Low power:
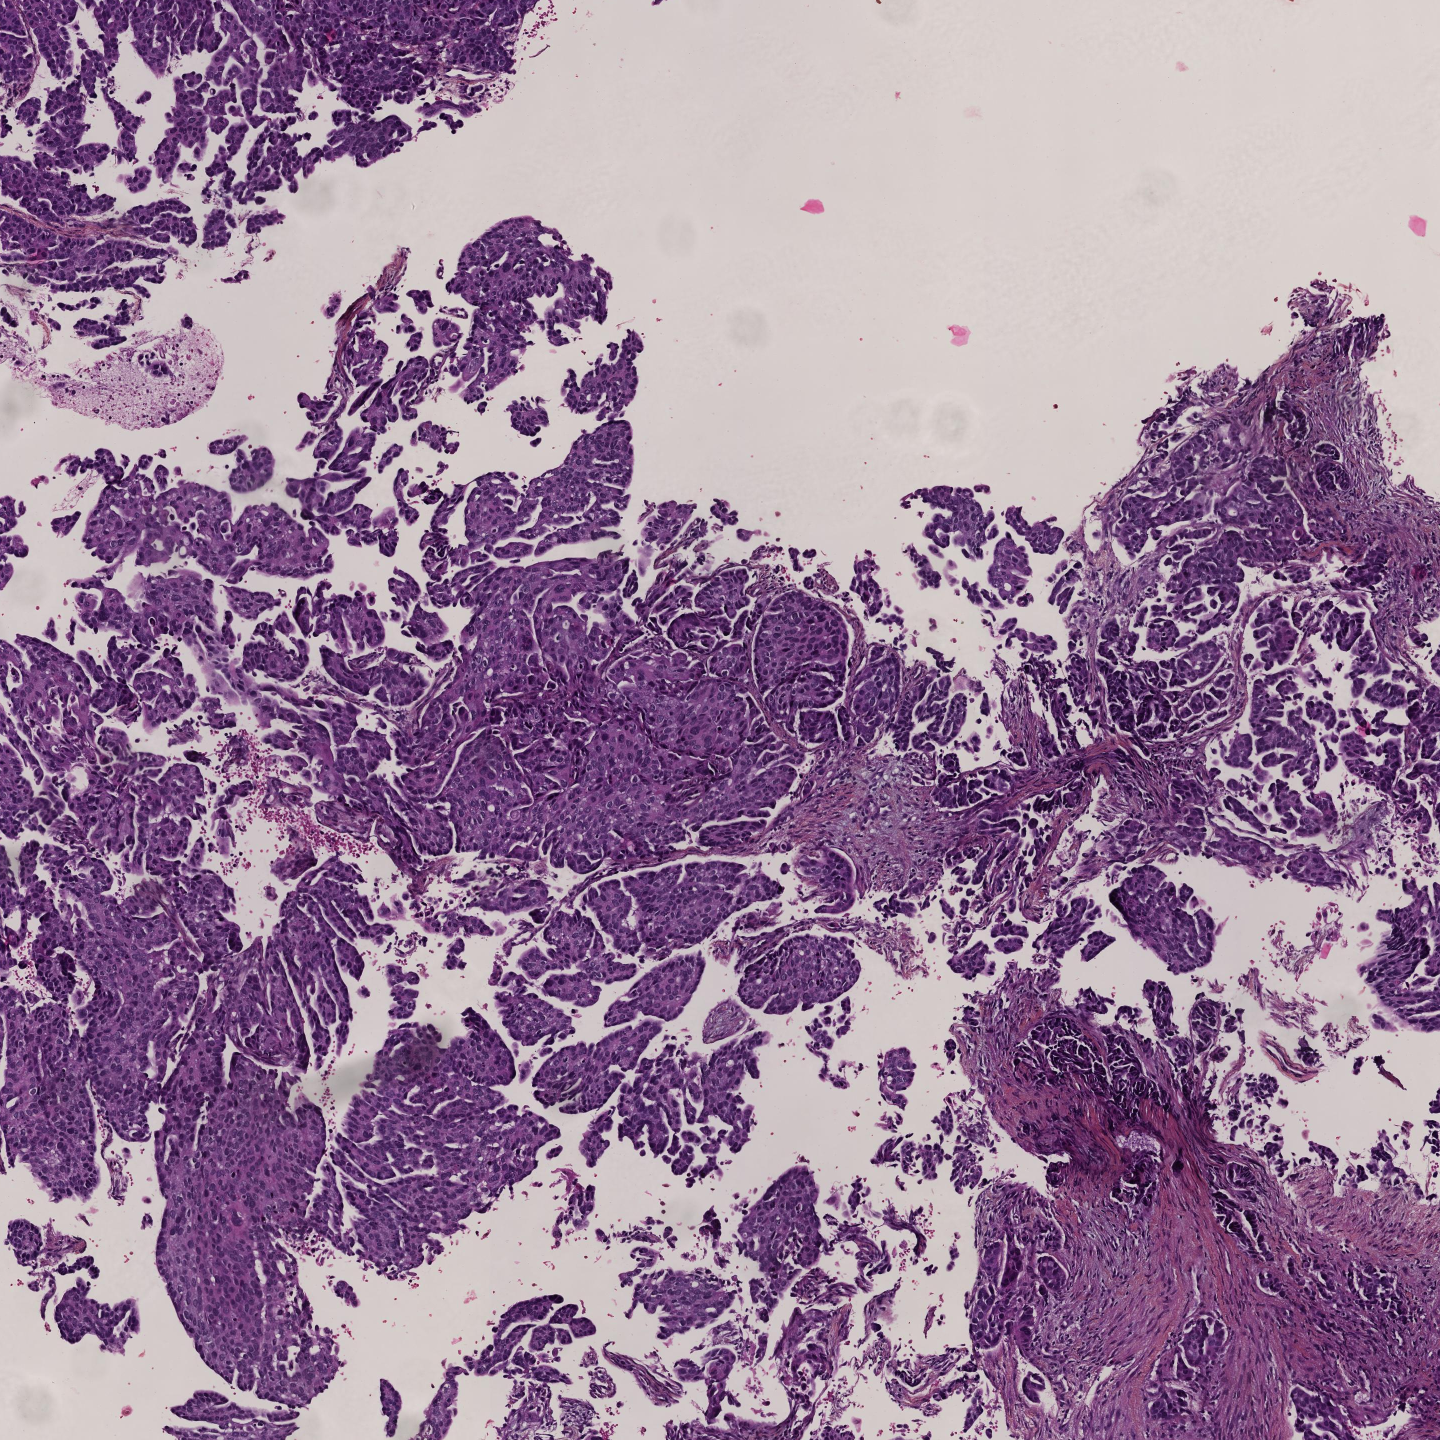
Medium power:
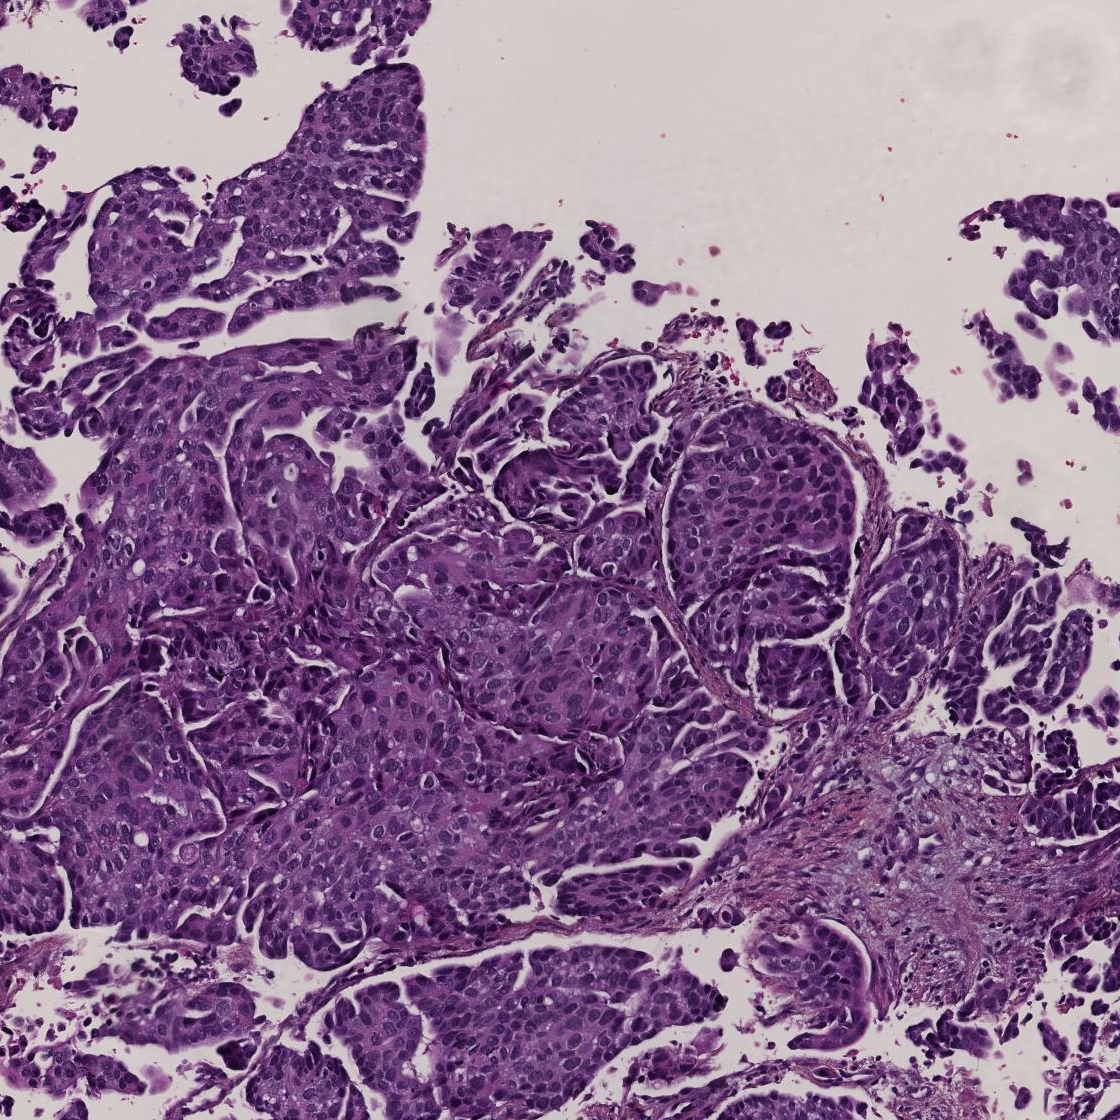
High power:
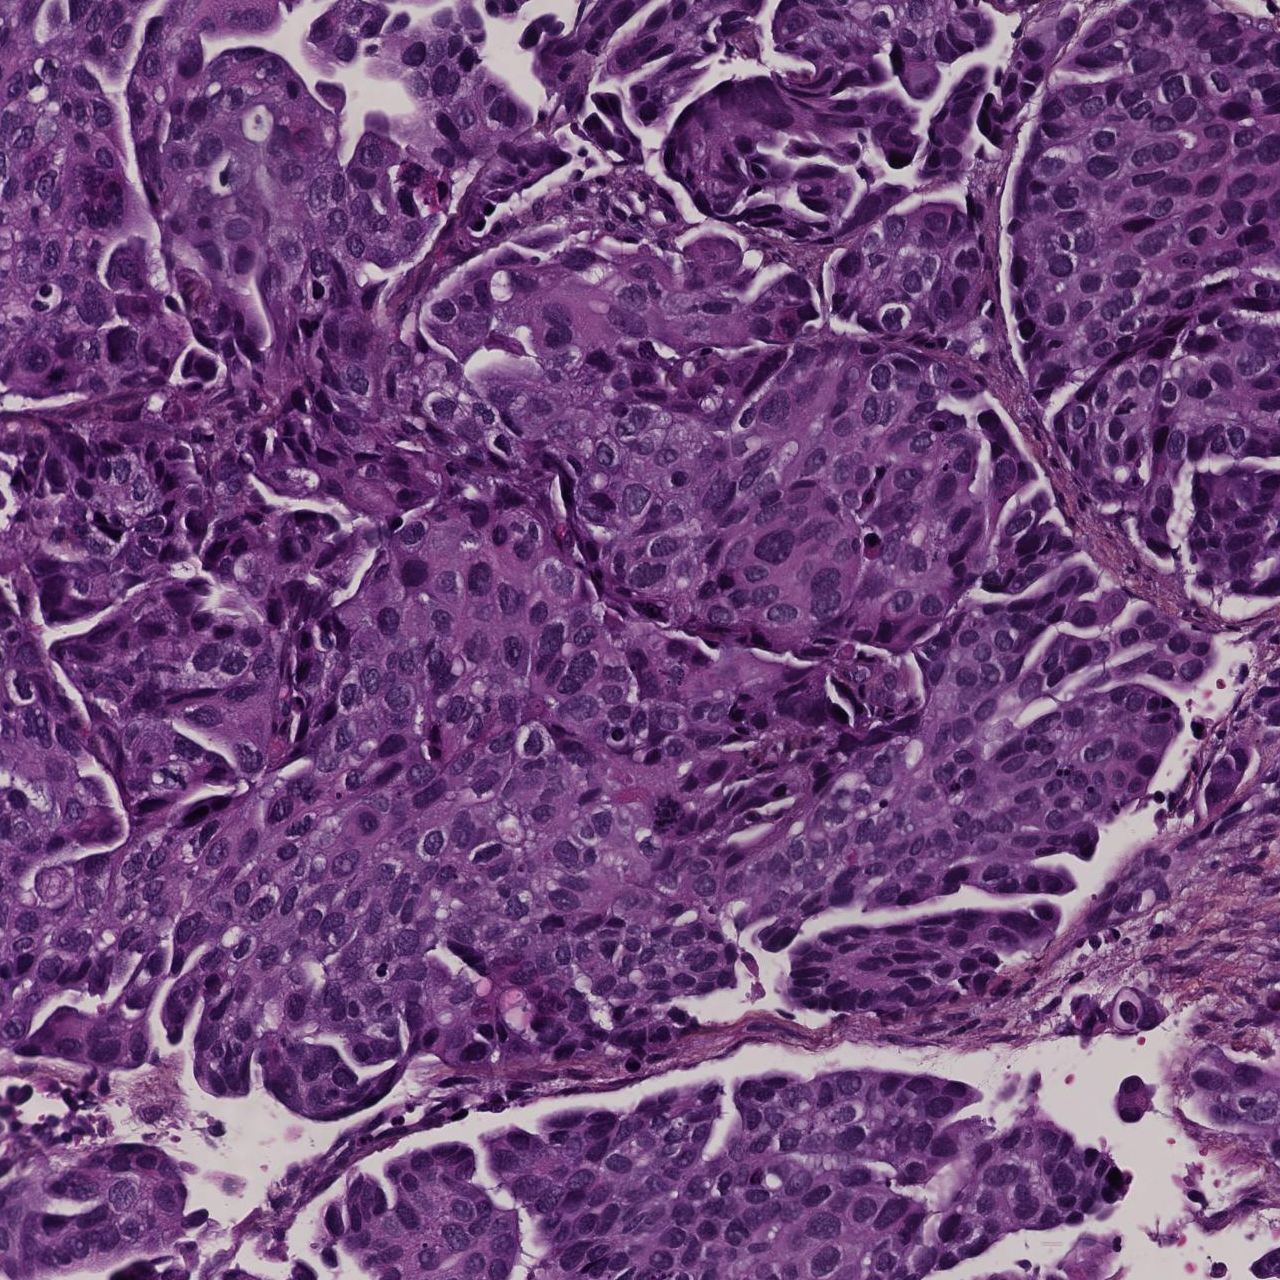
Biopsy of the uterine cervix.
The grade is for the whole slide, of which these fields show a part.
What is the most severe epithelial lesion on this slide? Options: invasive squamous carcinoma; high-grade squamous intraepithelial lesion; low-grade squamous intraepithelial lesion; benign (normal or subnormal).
Invasive squamous carcinoma.